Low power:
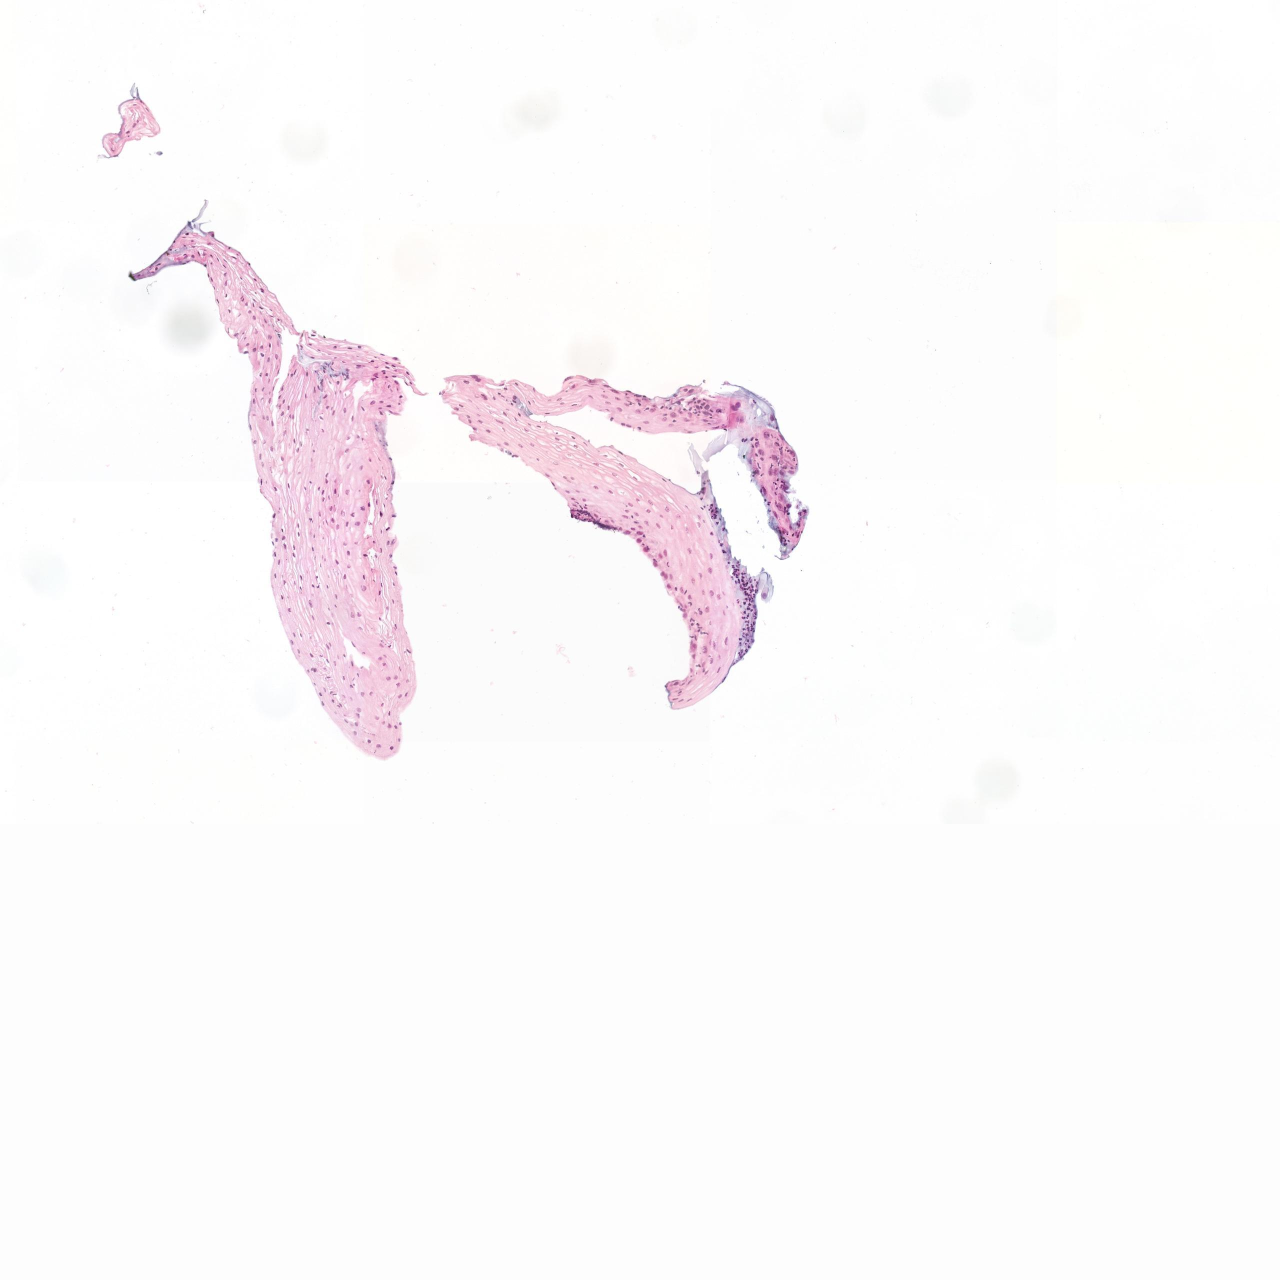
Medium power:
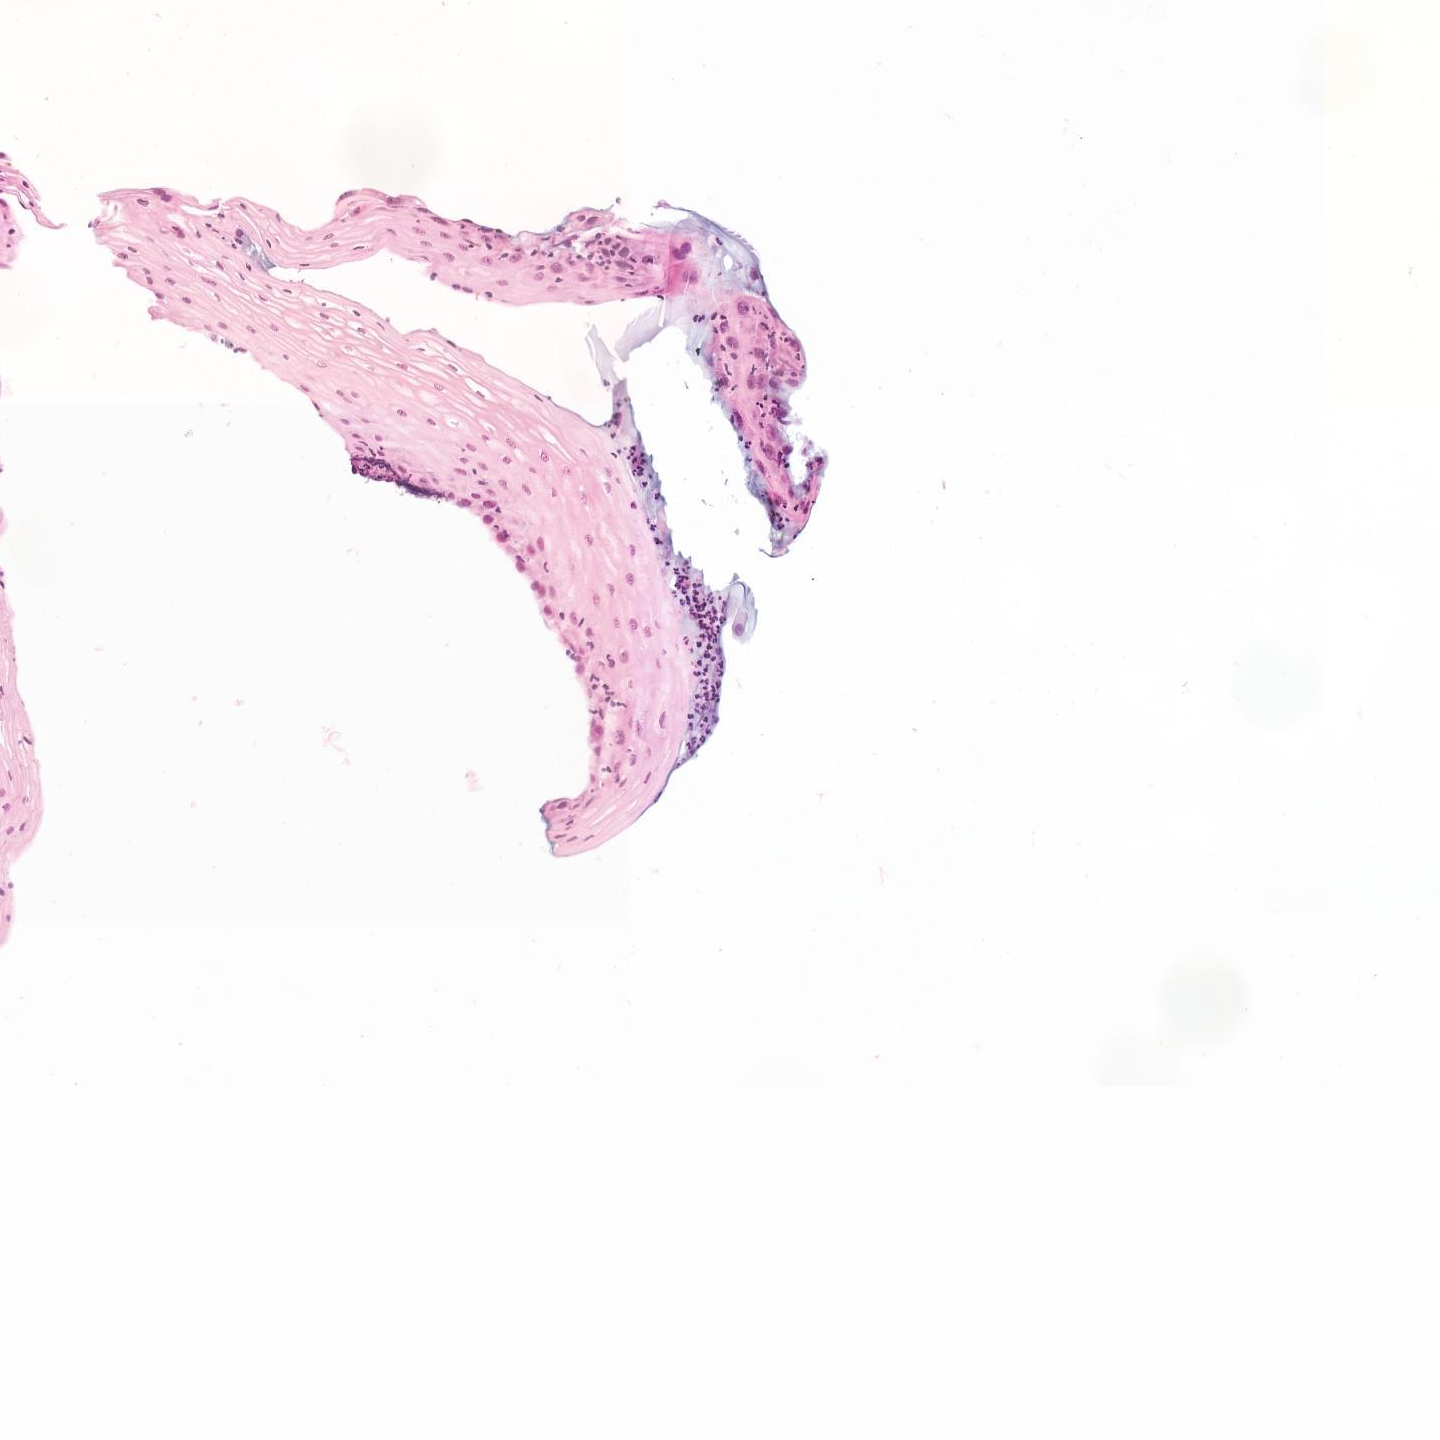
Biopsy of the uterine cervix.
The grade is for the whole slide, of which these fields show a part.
Most severe finding on the slide: benign (normal or subnormal).